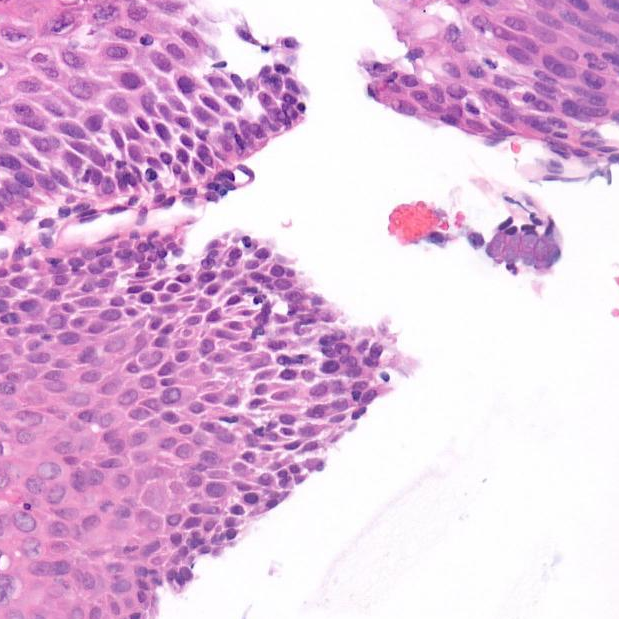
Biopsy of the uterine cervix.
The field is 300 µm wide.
HSIL (high-grade squamous intraepithelial lesion).